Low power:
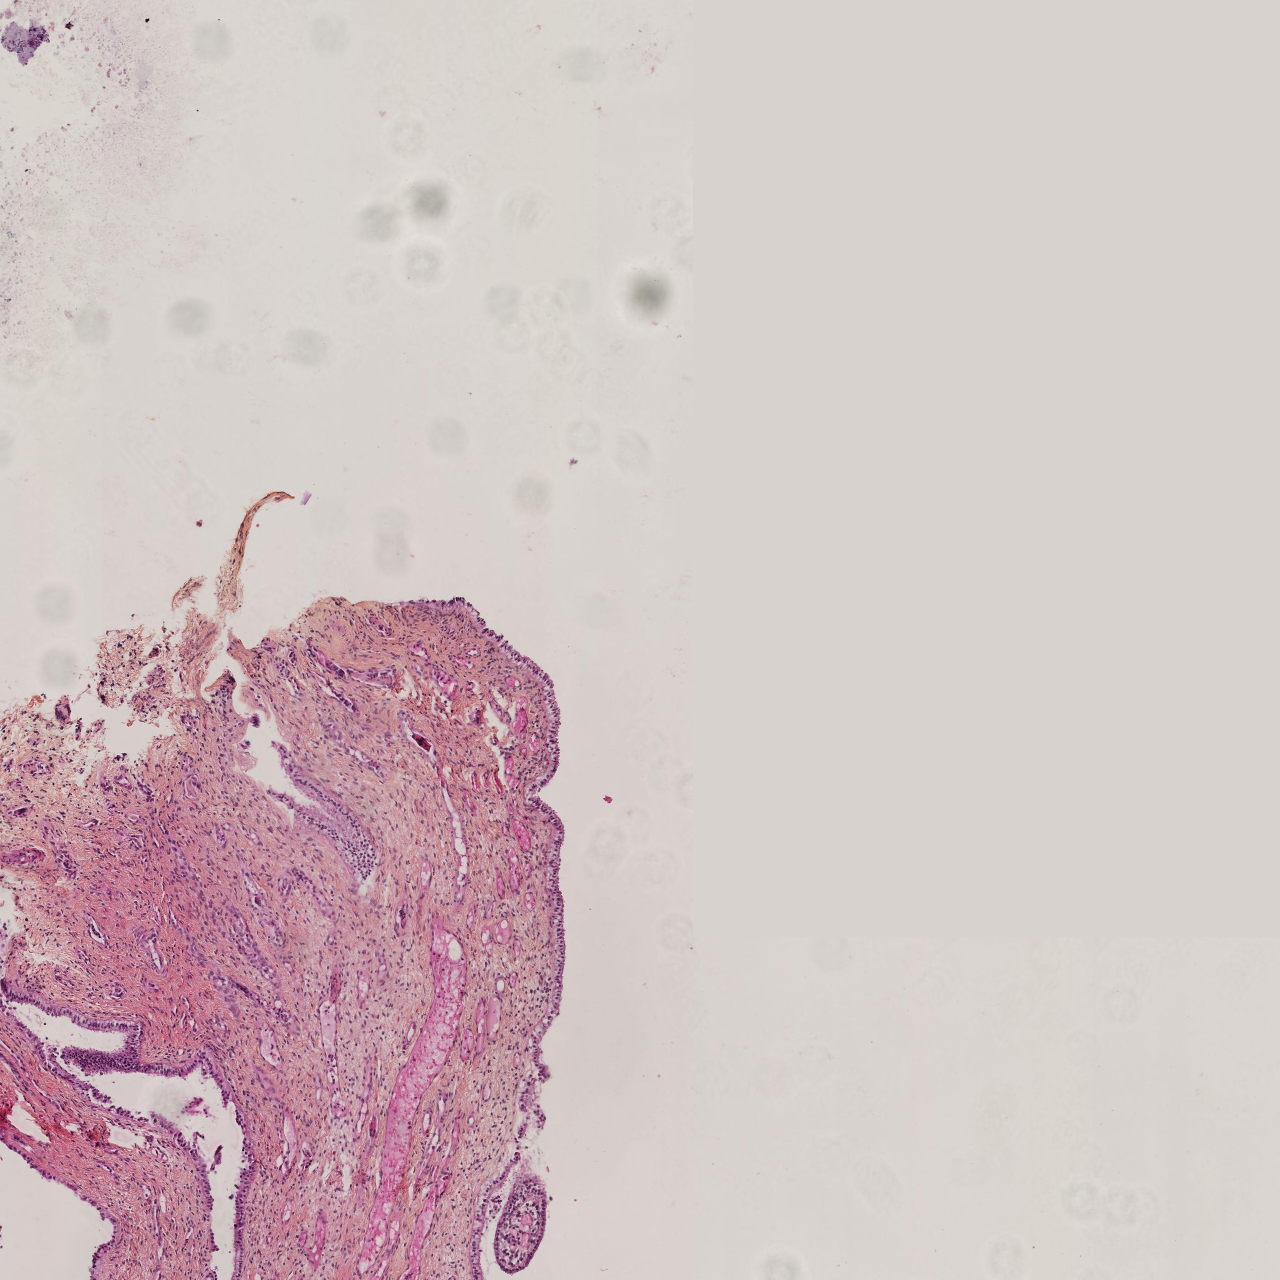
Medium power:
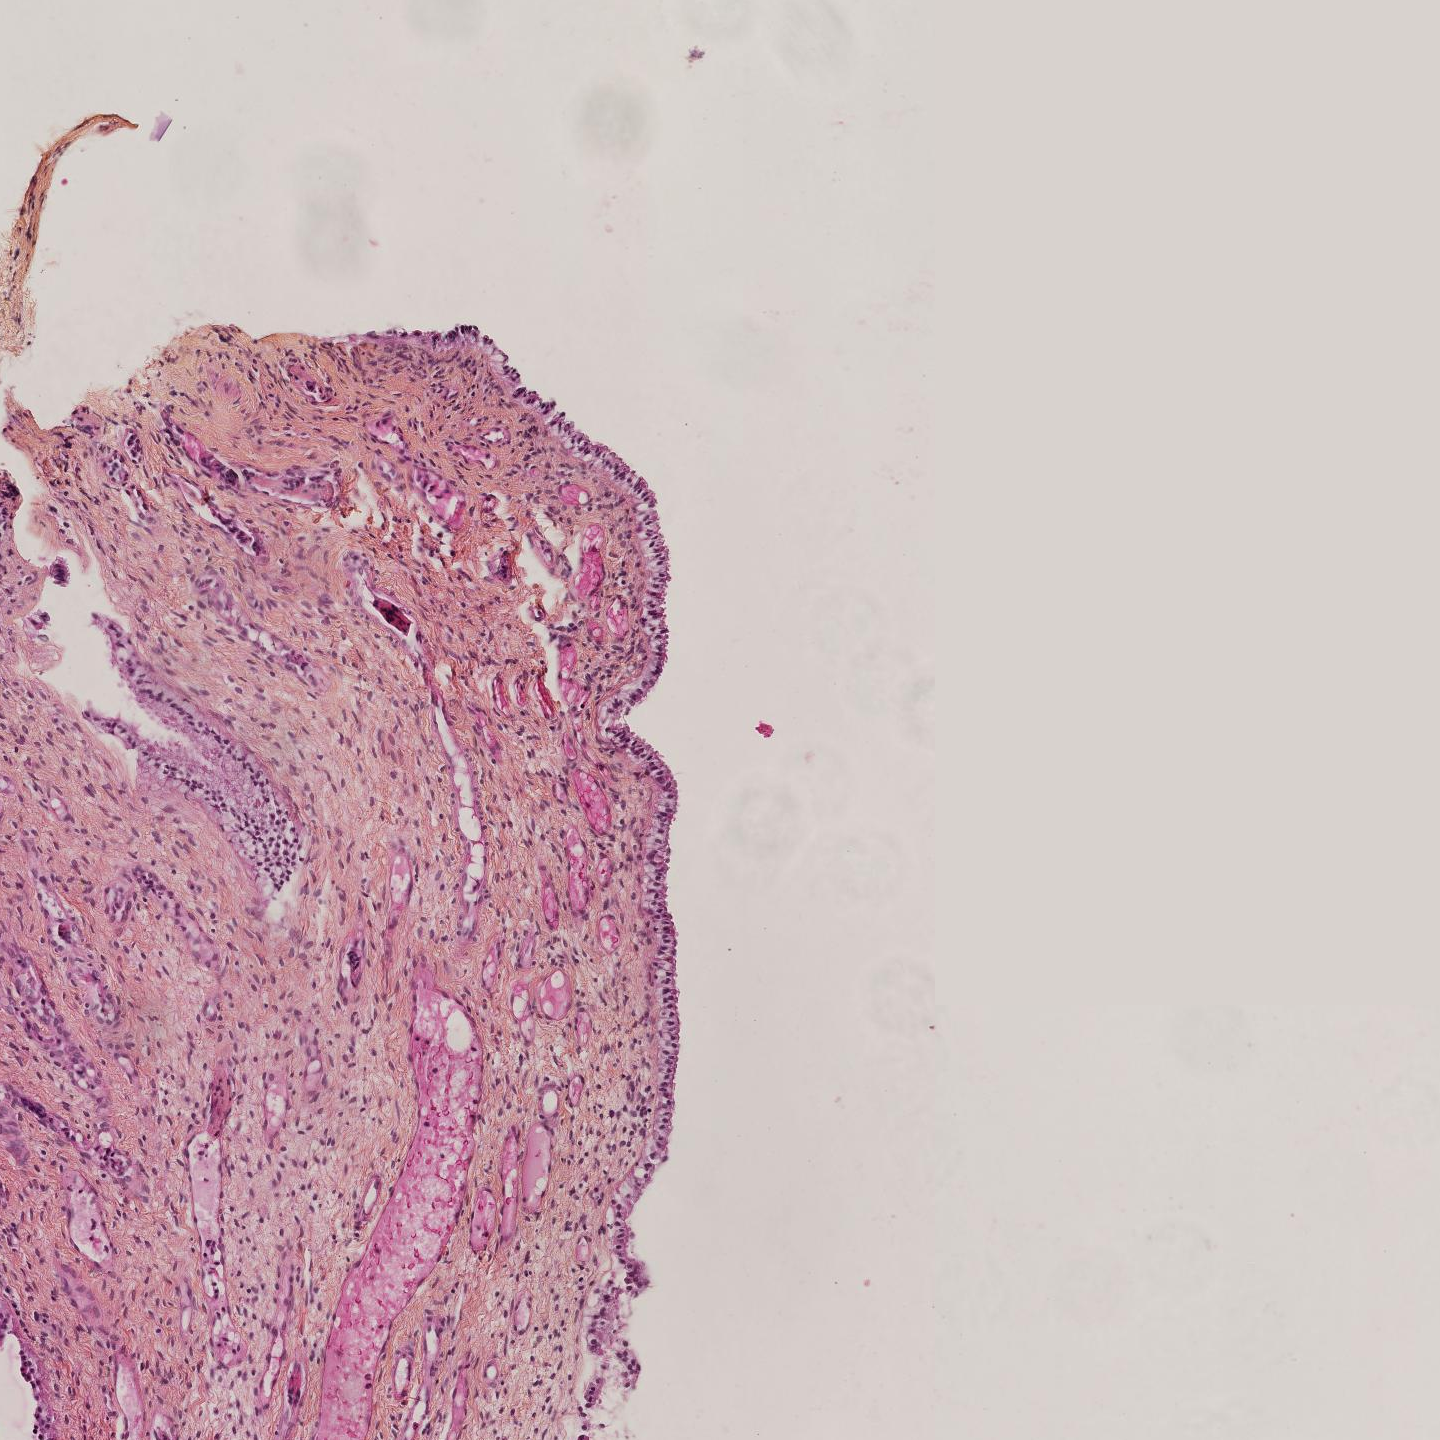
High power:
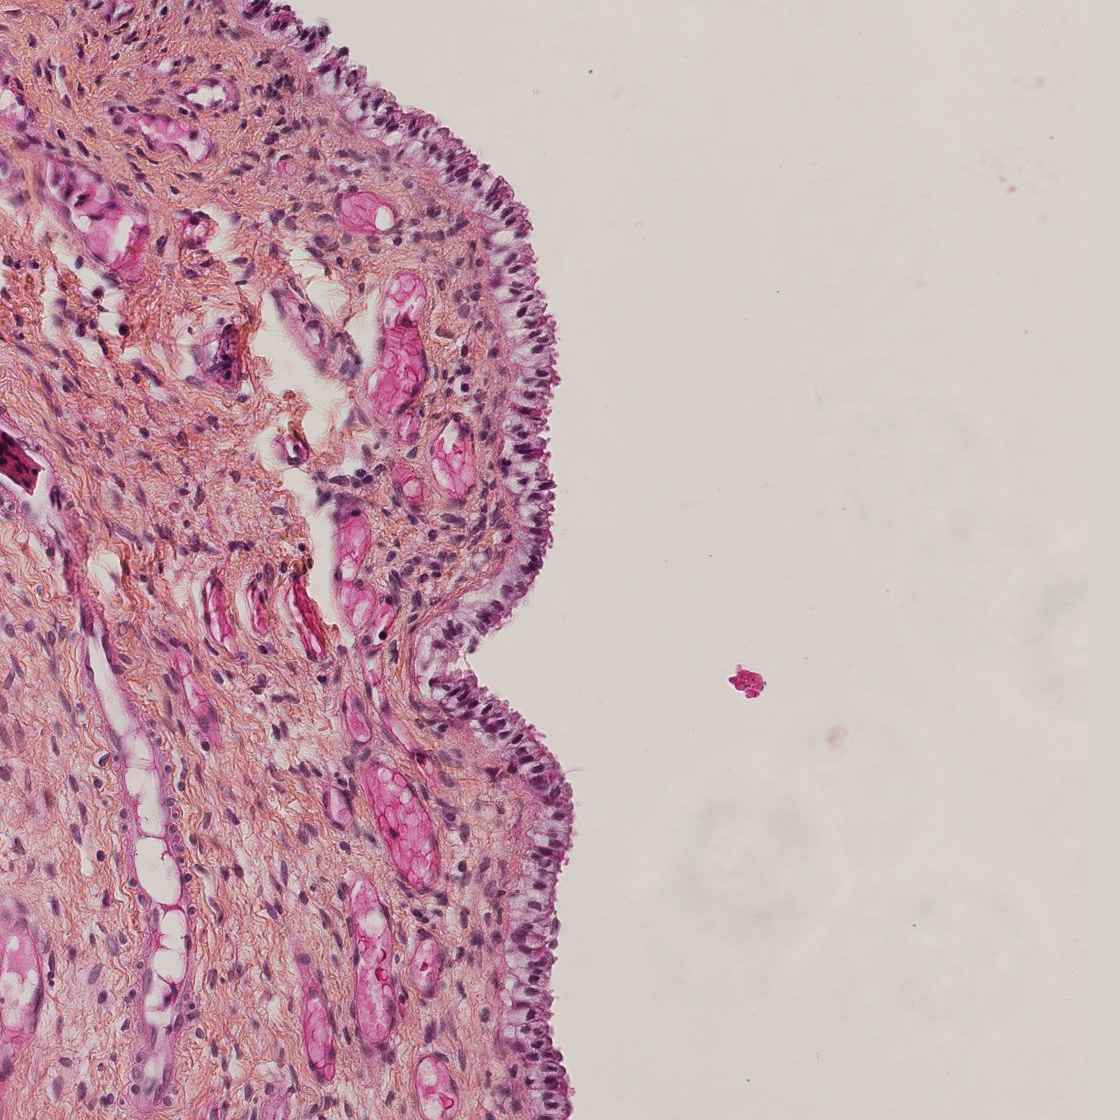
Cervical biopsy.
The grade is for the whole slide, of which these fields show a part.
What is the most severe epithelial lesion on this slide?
Most severe finding on the slide: benign.